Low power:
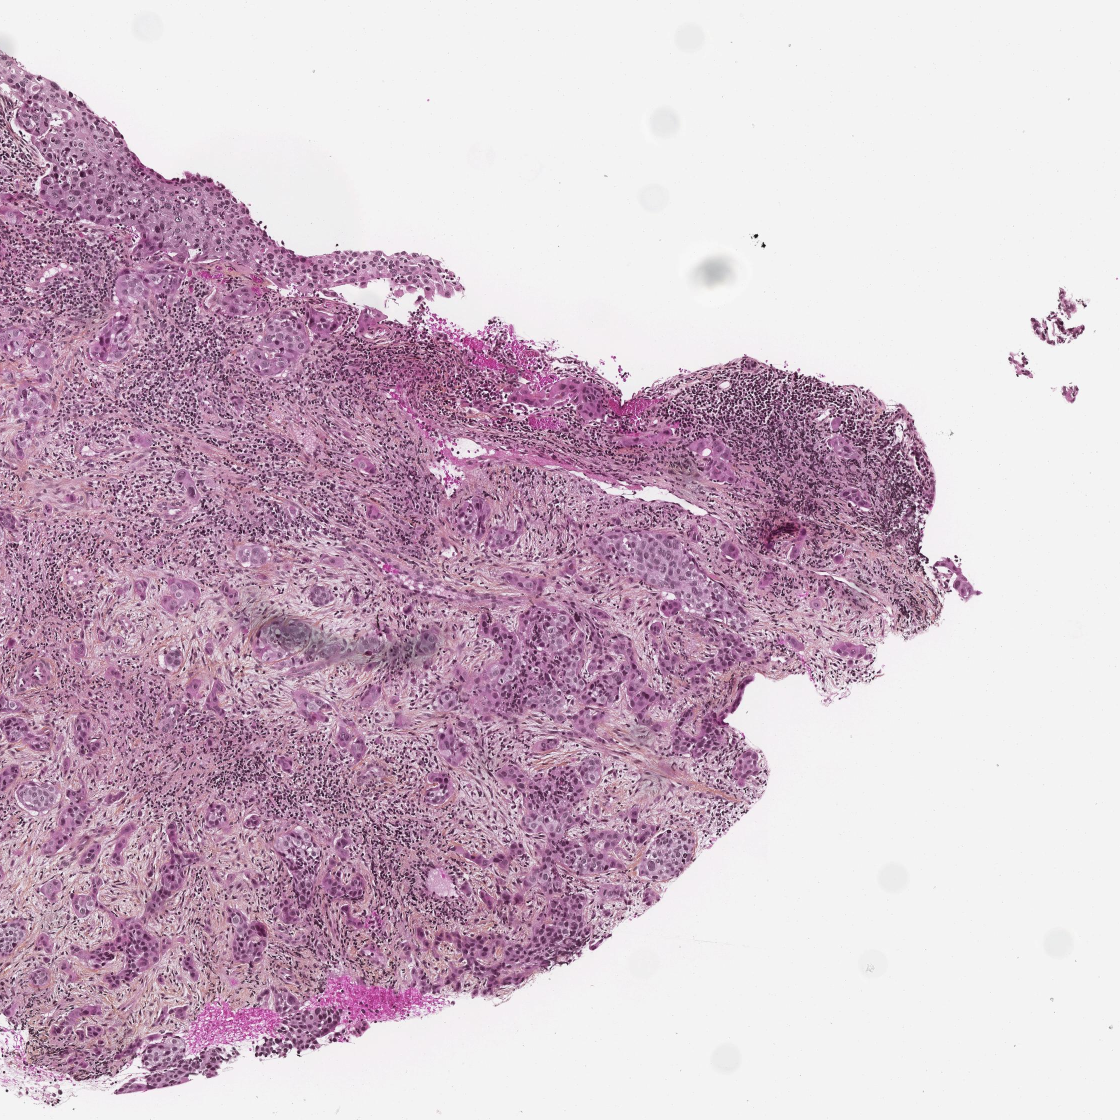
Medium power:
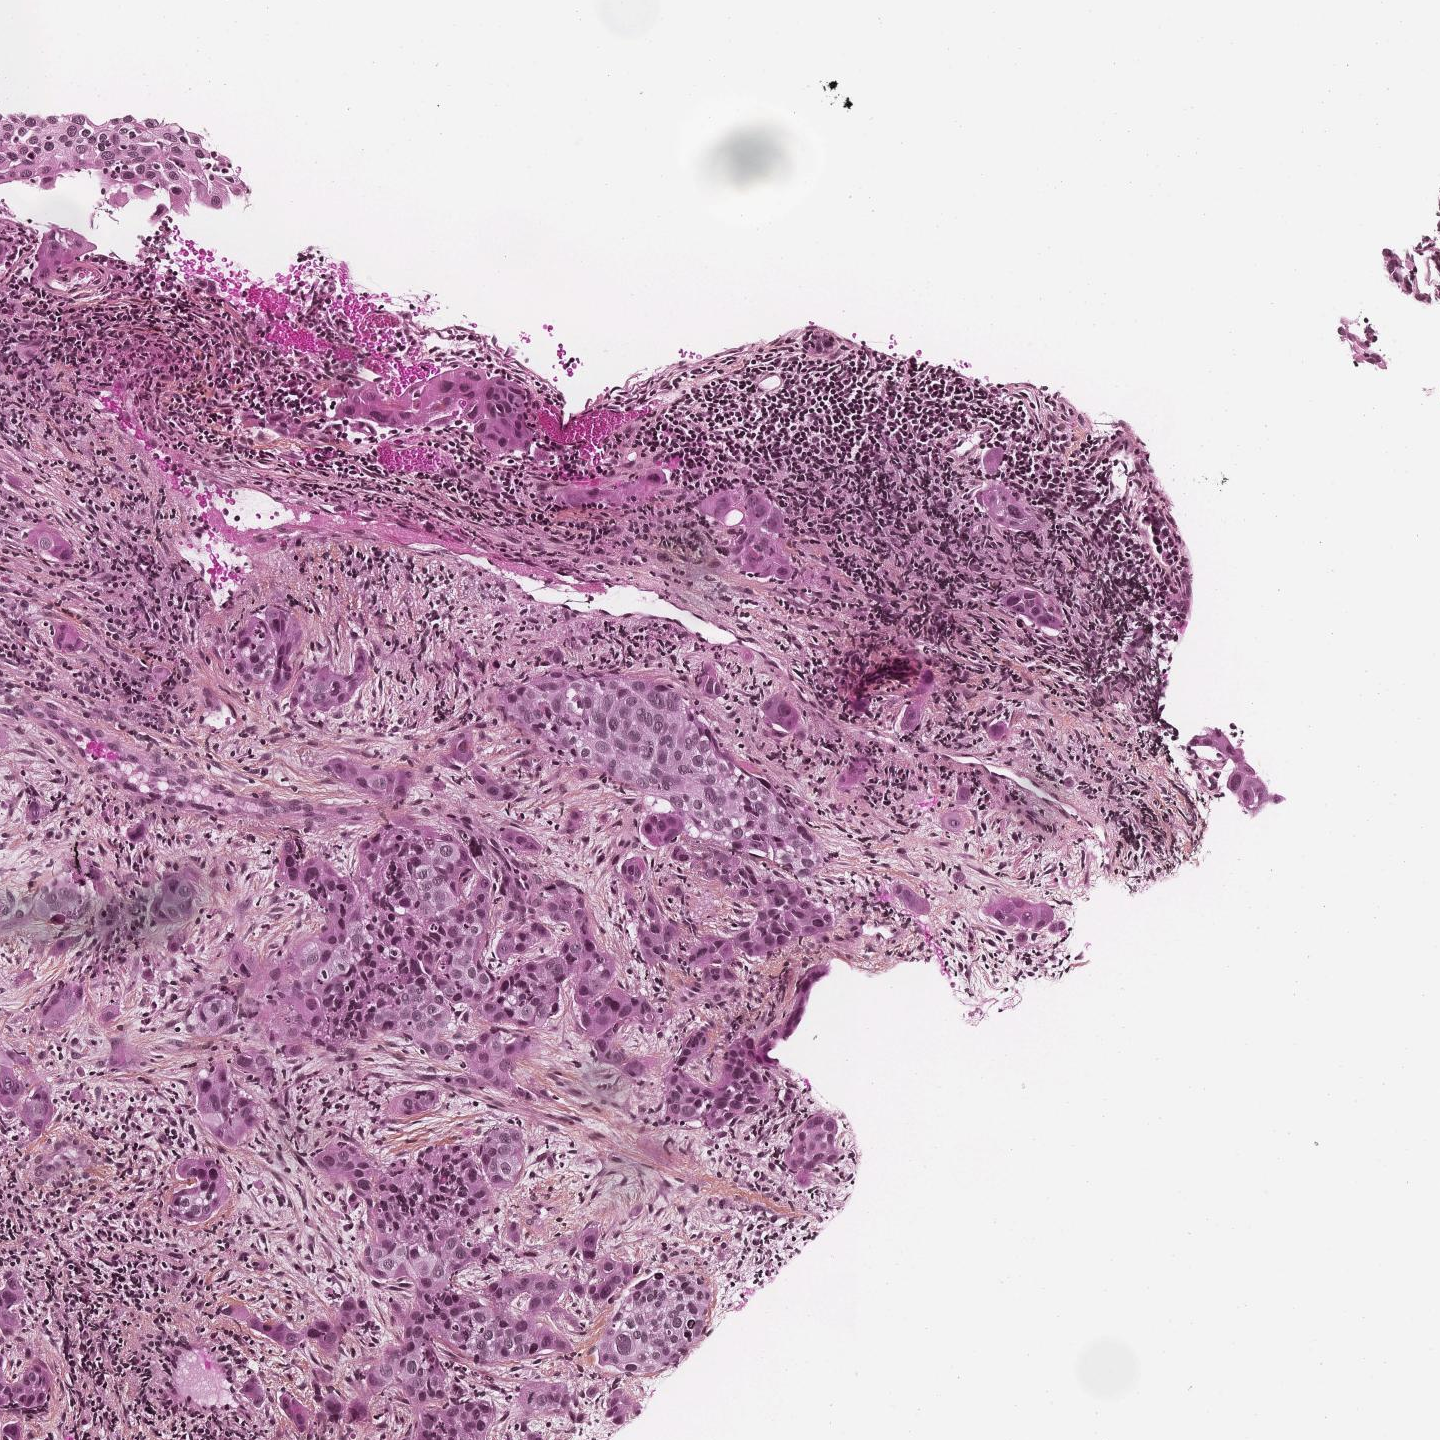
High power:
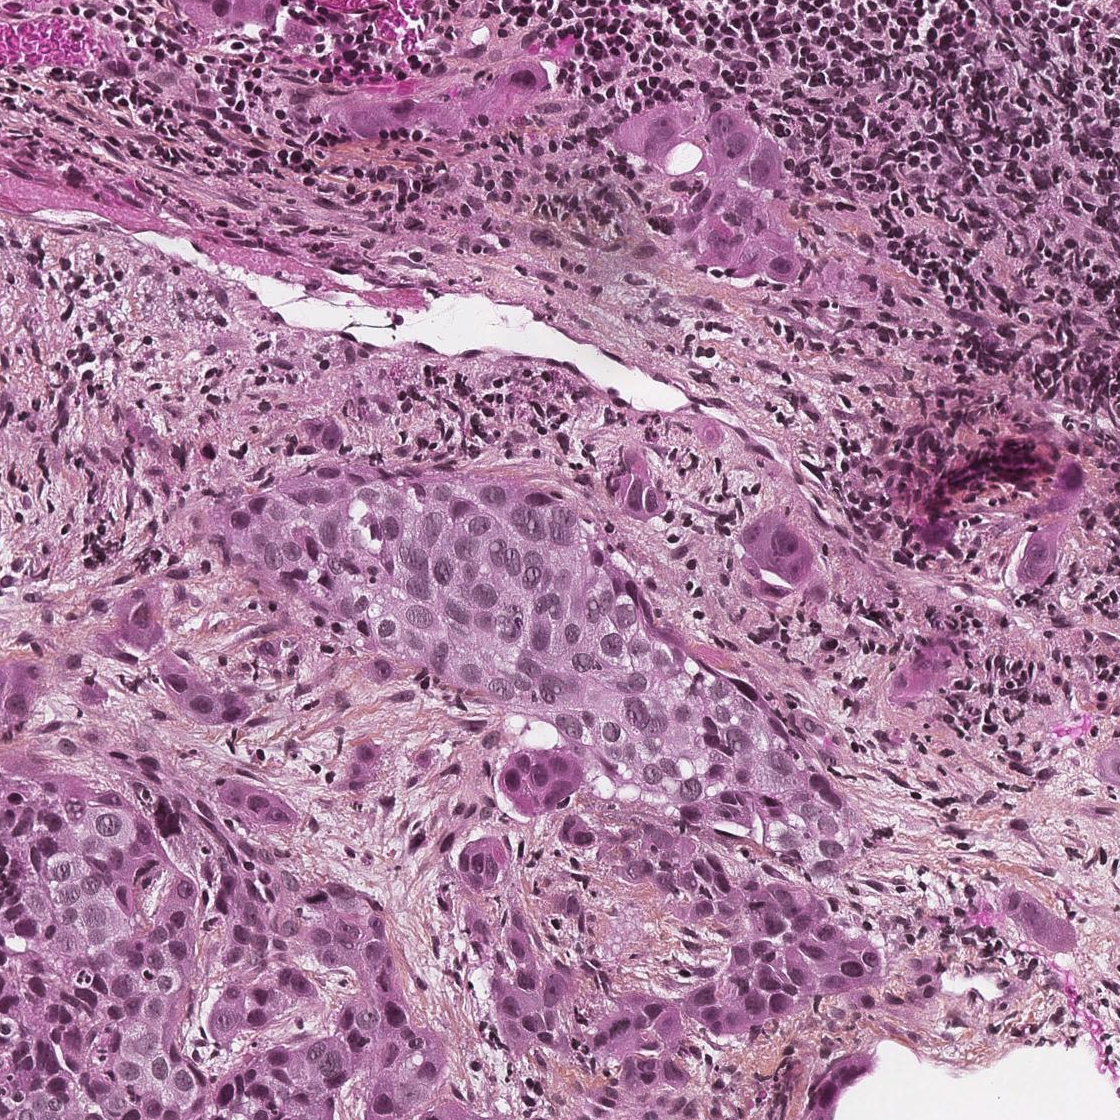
Biopsy of the uterine cervix.
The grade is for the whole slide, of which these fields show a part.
Invasive cancer (squamous carcinoma).